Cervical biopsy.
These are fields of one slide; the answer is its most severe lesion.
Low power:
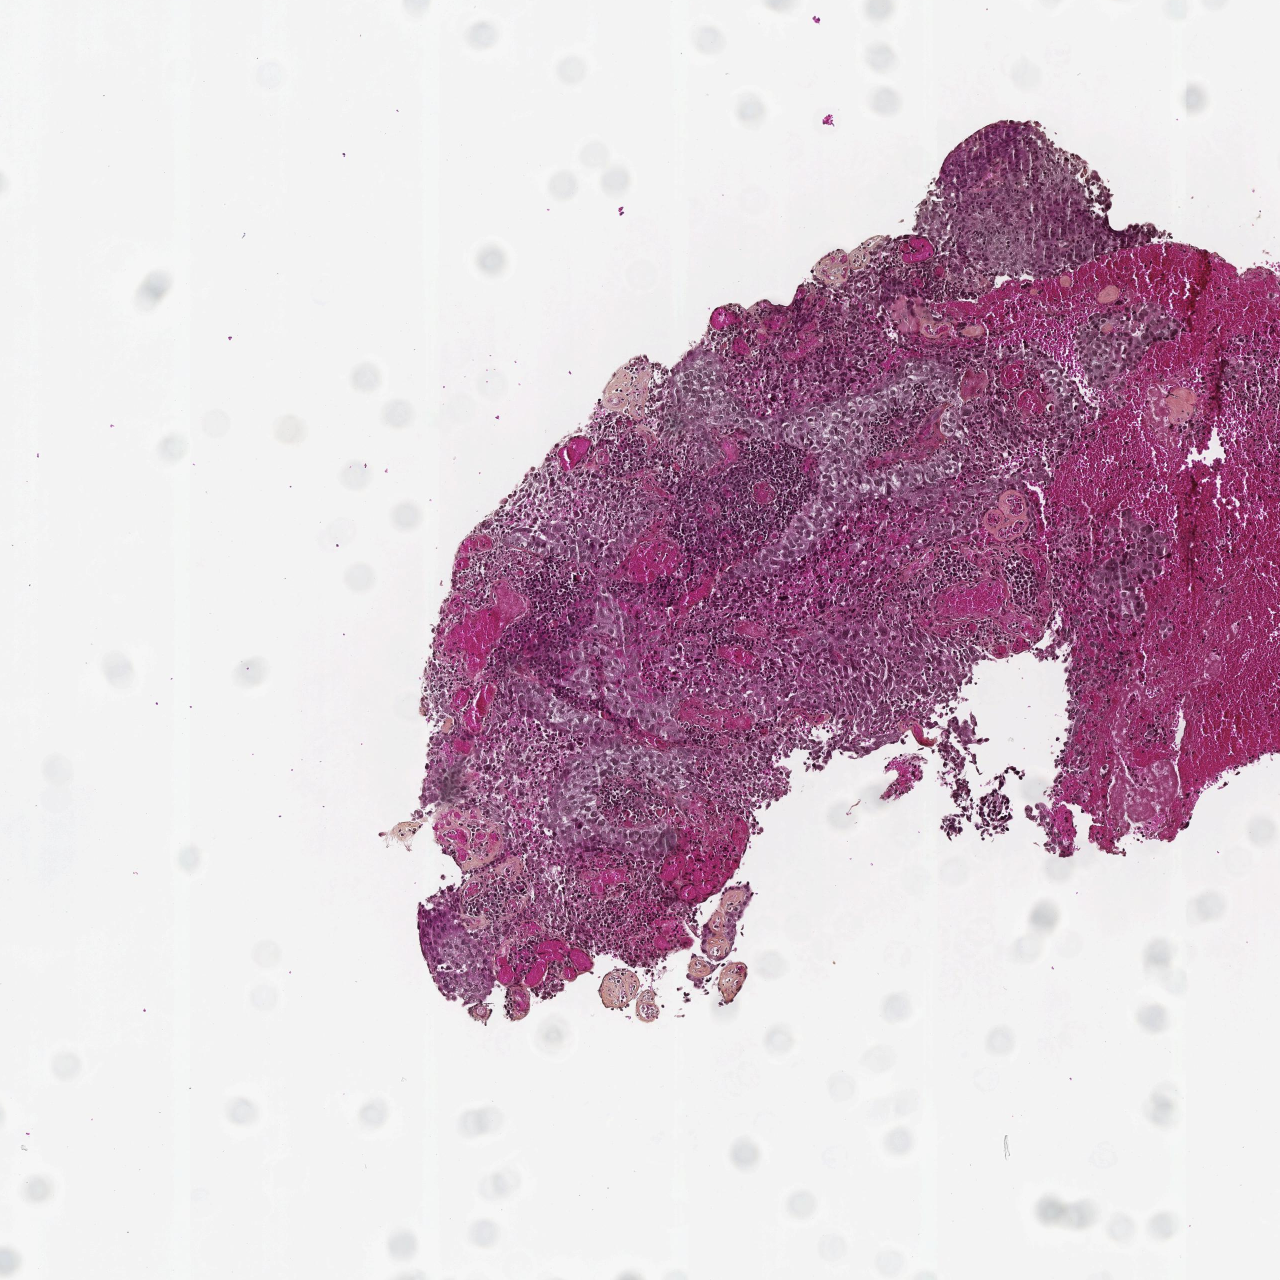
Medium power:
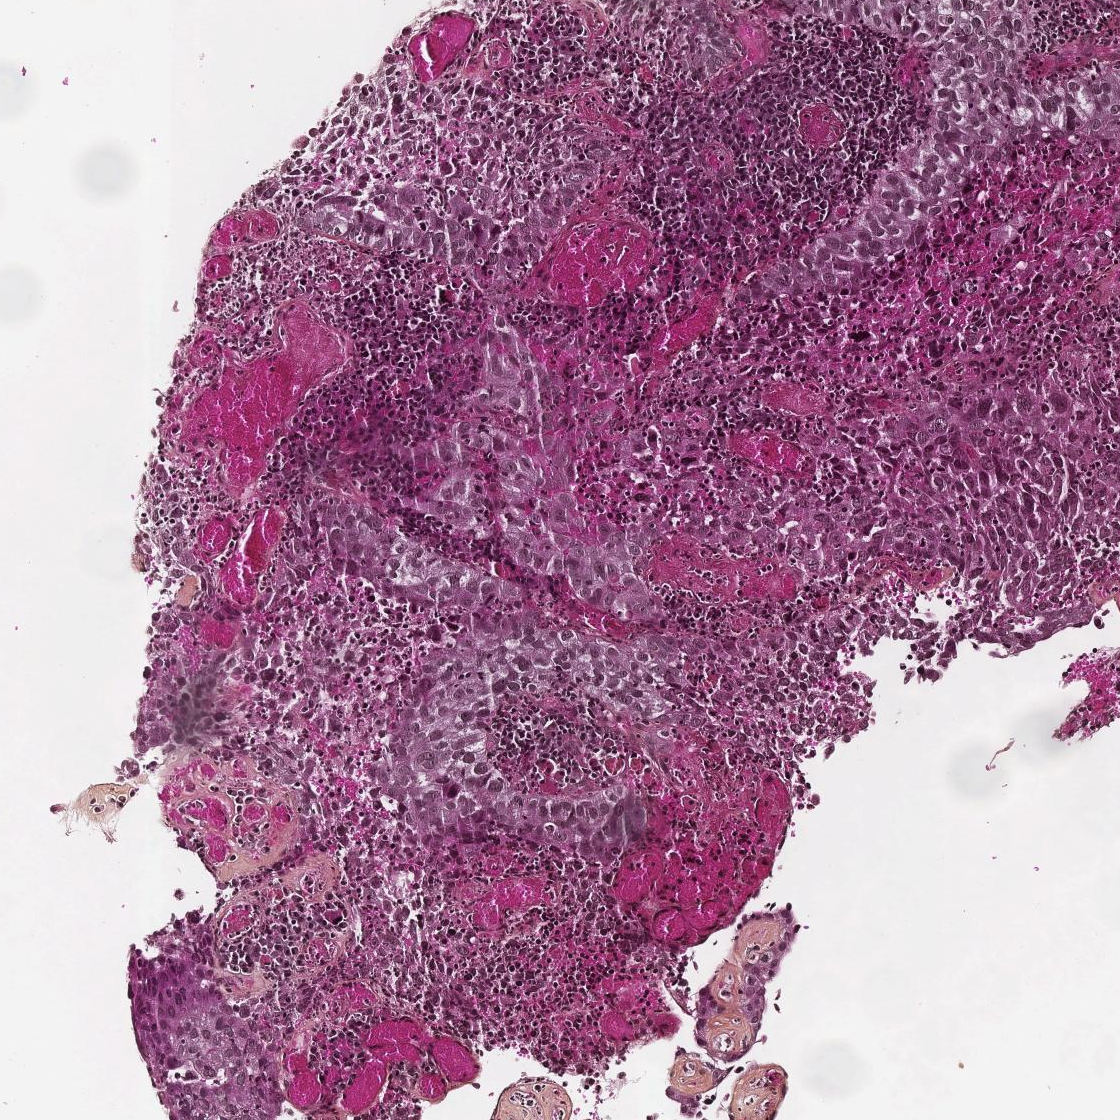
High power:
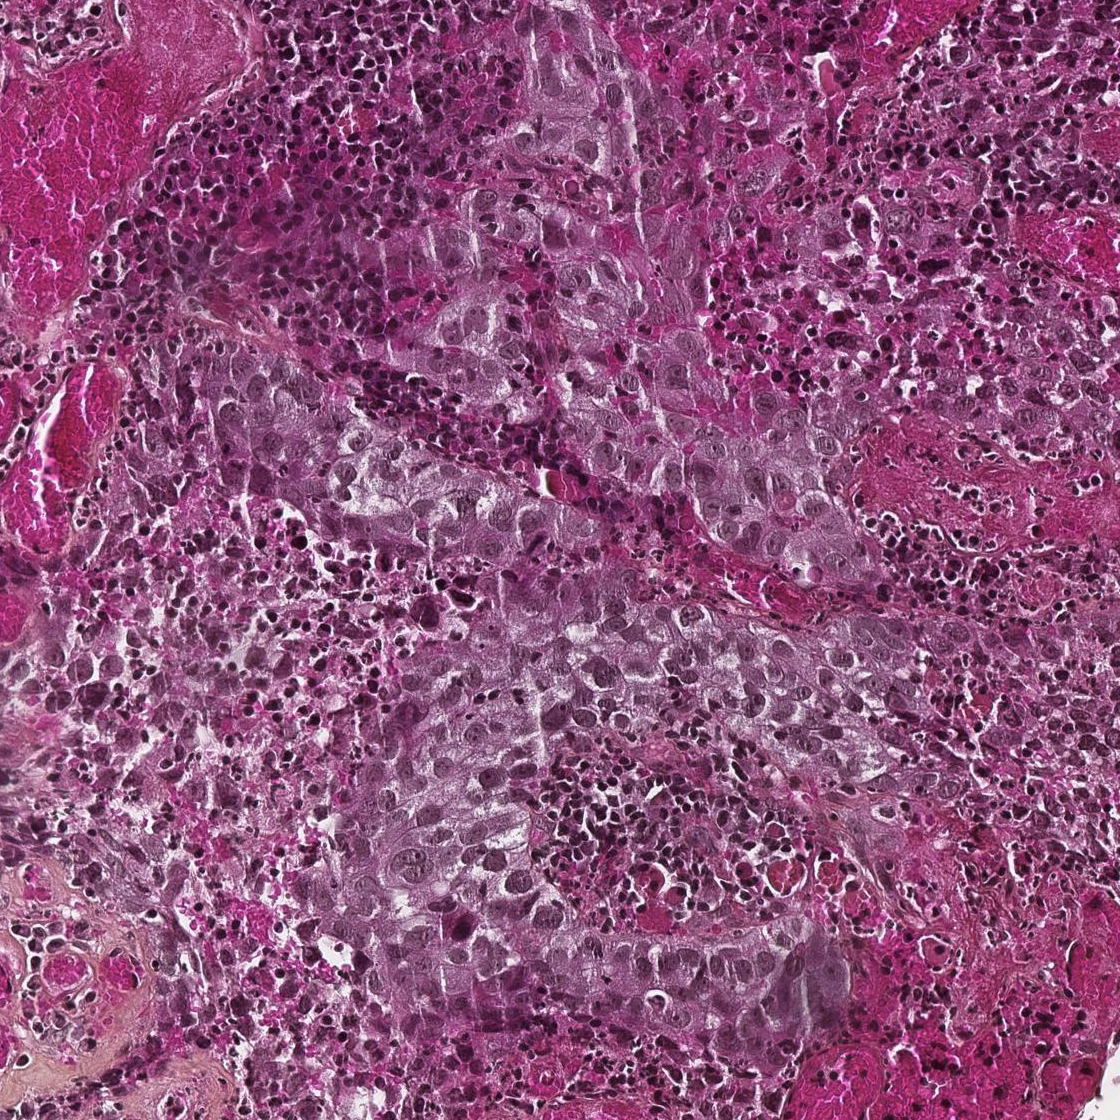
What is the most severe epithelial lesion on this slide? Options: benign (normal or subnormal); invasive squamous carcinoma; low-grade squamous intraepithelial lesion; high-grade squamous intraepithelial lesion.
Invasive squamous carcinoma.